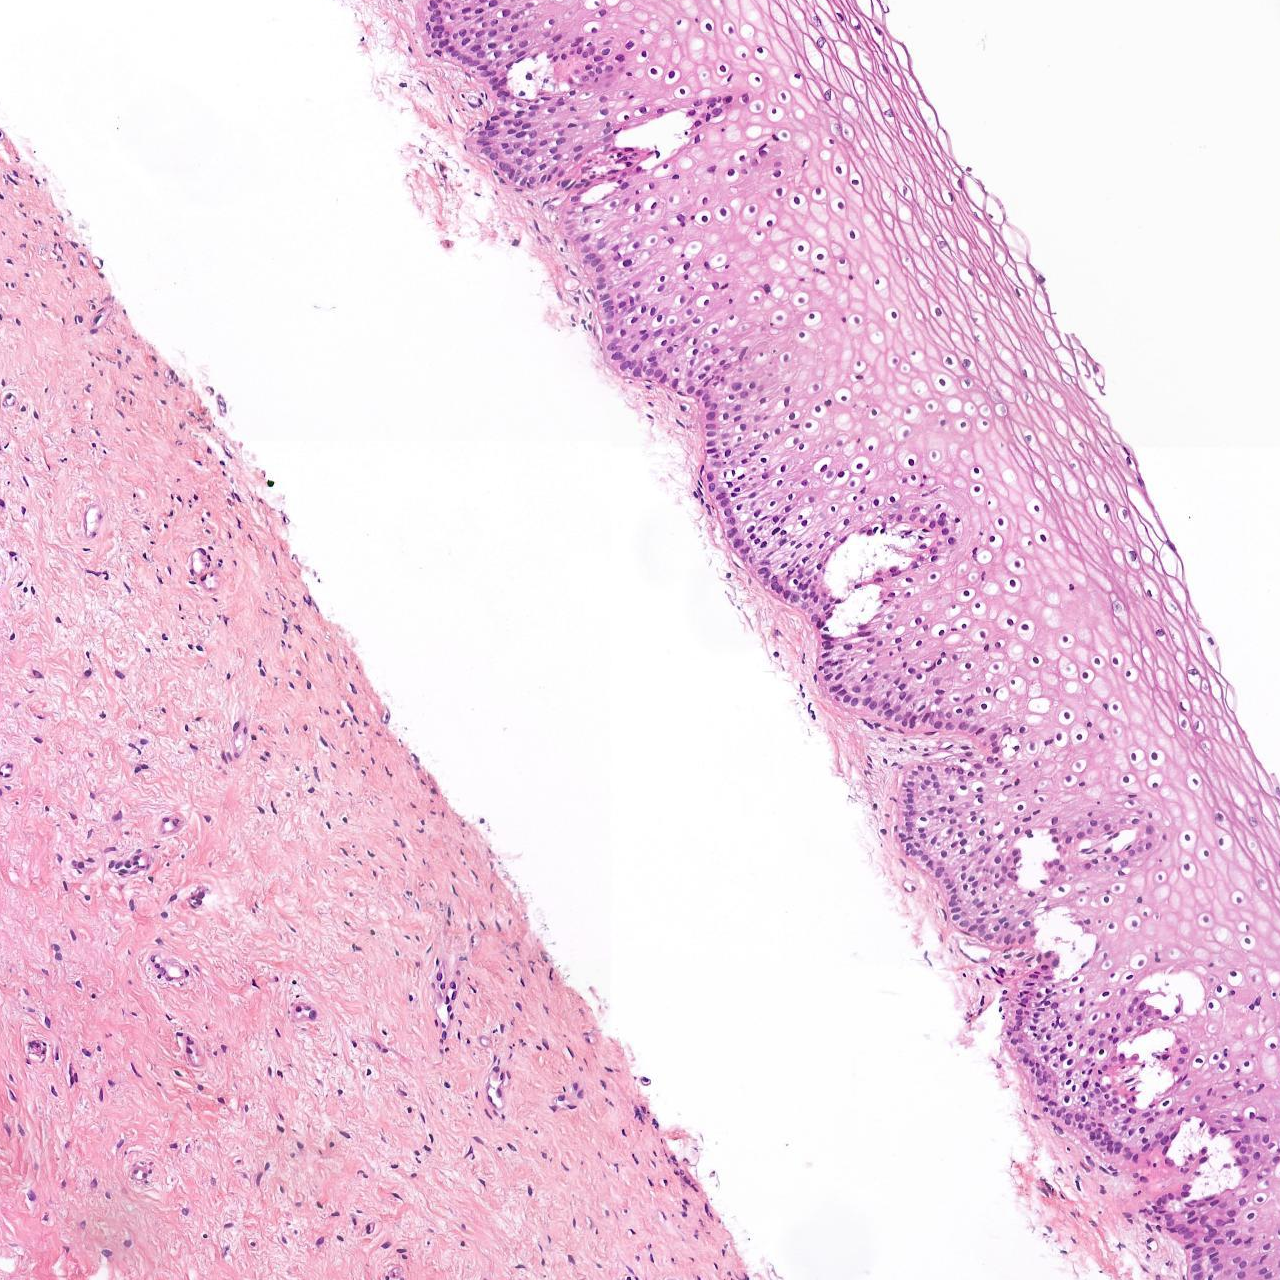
Biopsy of the uterine cervix.
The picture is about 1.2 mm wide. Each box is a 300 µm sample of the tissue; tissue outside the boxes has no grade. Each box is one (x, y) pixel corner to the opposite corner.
Benign (normal or subnormal): (784, 504) to (1094, 813)